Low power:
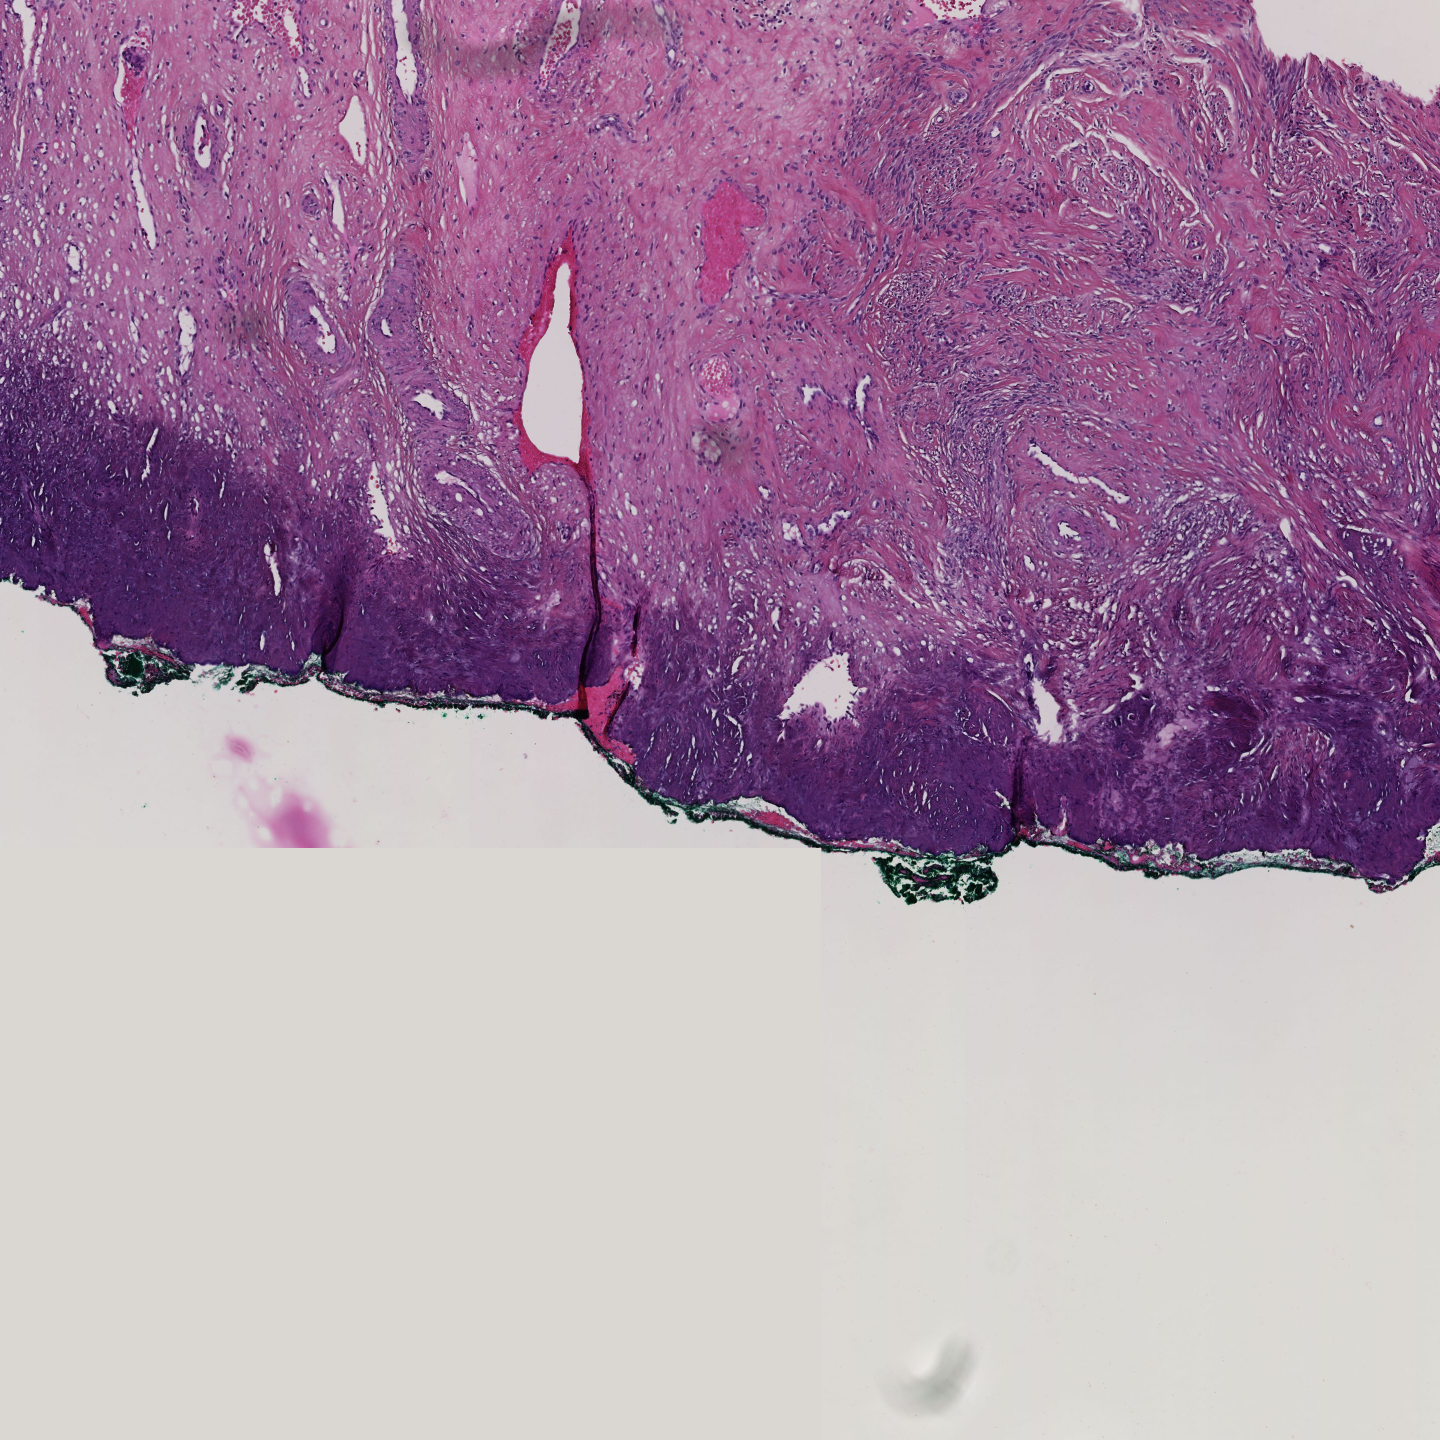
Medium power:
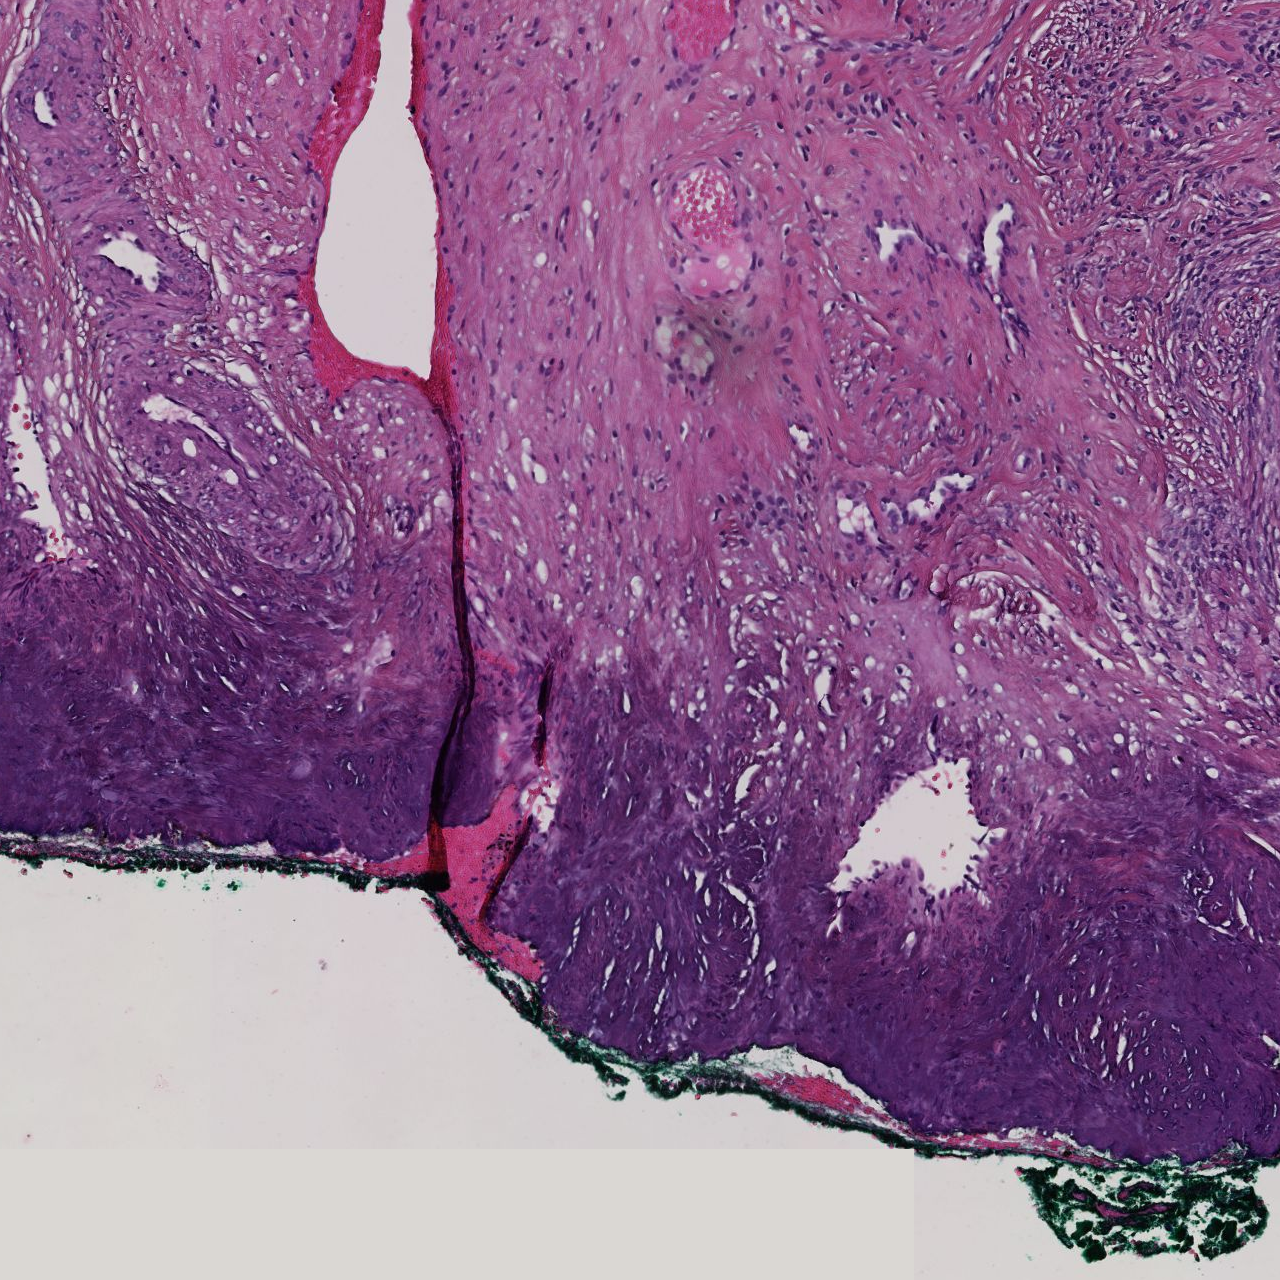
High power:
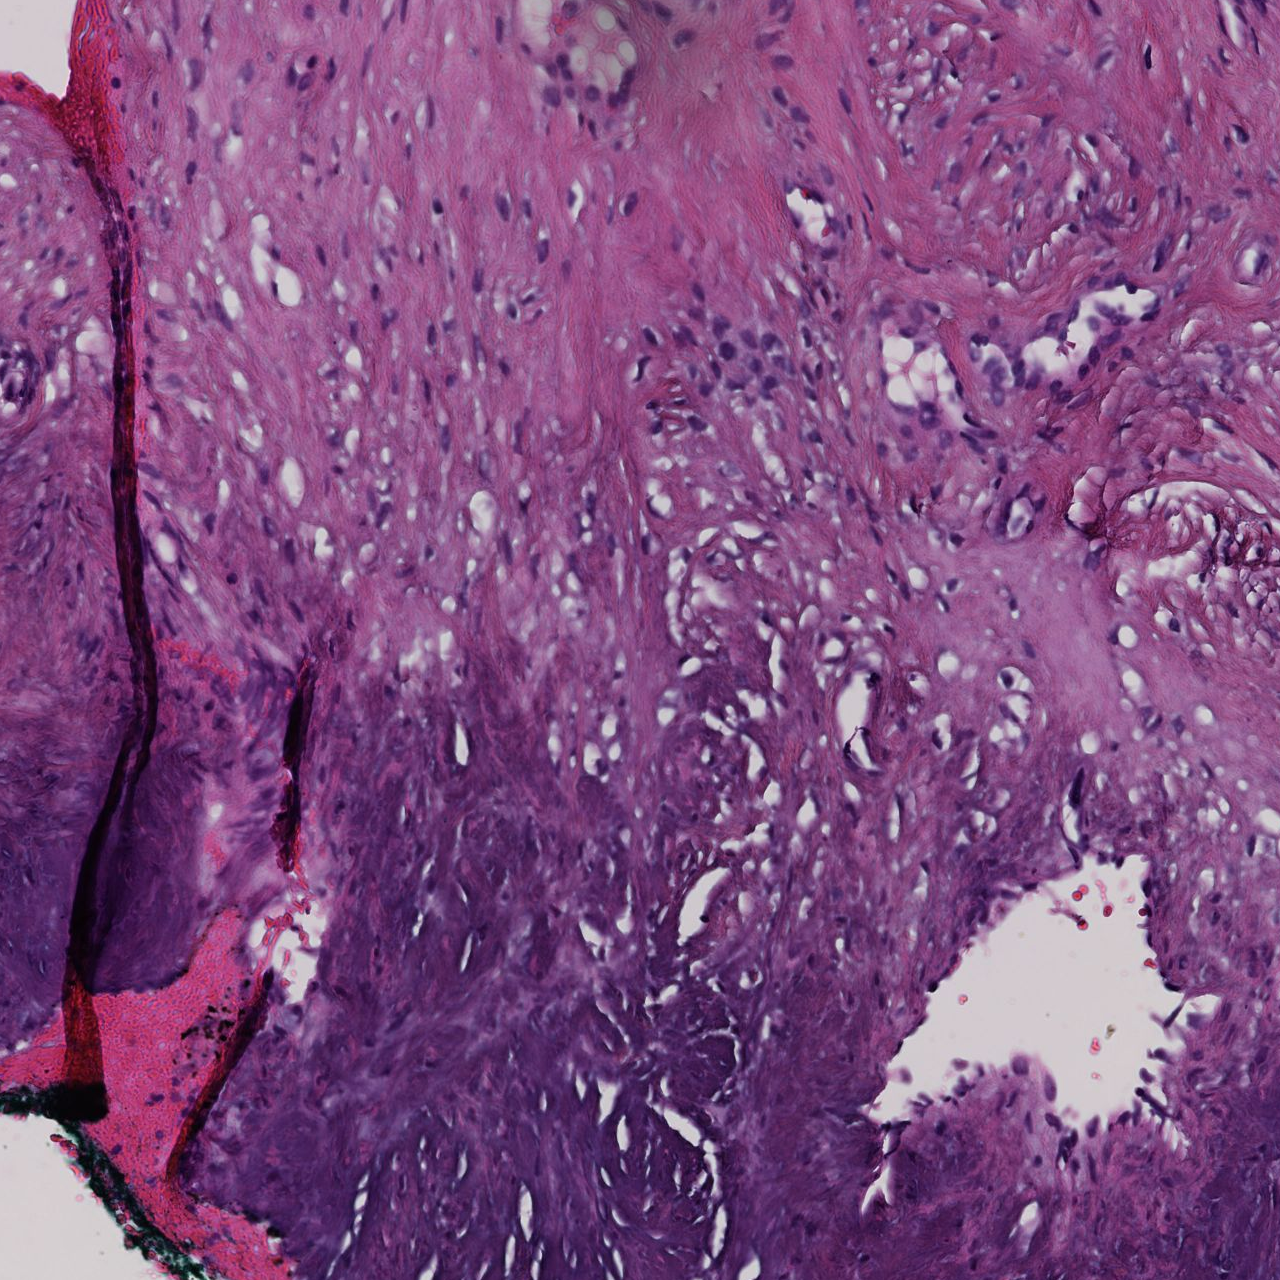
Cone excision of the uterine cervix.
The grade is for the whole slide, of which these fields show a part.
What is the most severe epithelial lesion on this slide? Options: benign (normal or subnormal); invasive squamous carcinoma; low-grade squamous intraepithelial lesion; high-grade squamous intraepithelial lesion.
Low-grade squamous intraepithelial lesion.